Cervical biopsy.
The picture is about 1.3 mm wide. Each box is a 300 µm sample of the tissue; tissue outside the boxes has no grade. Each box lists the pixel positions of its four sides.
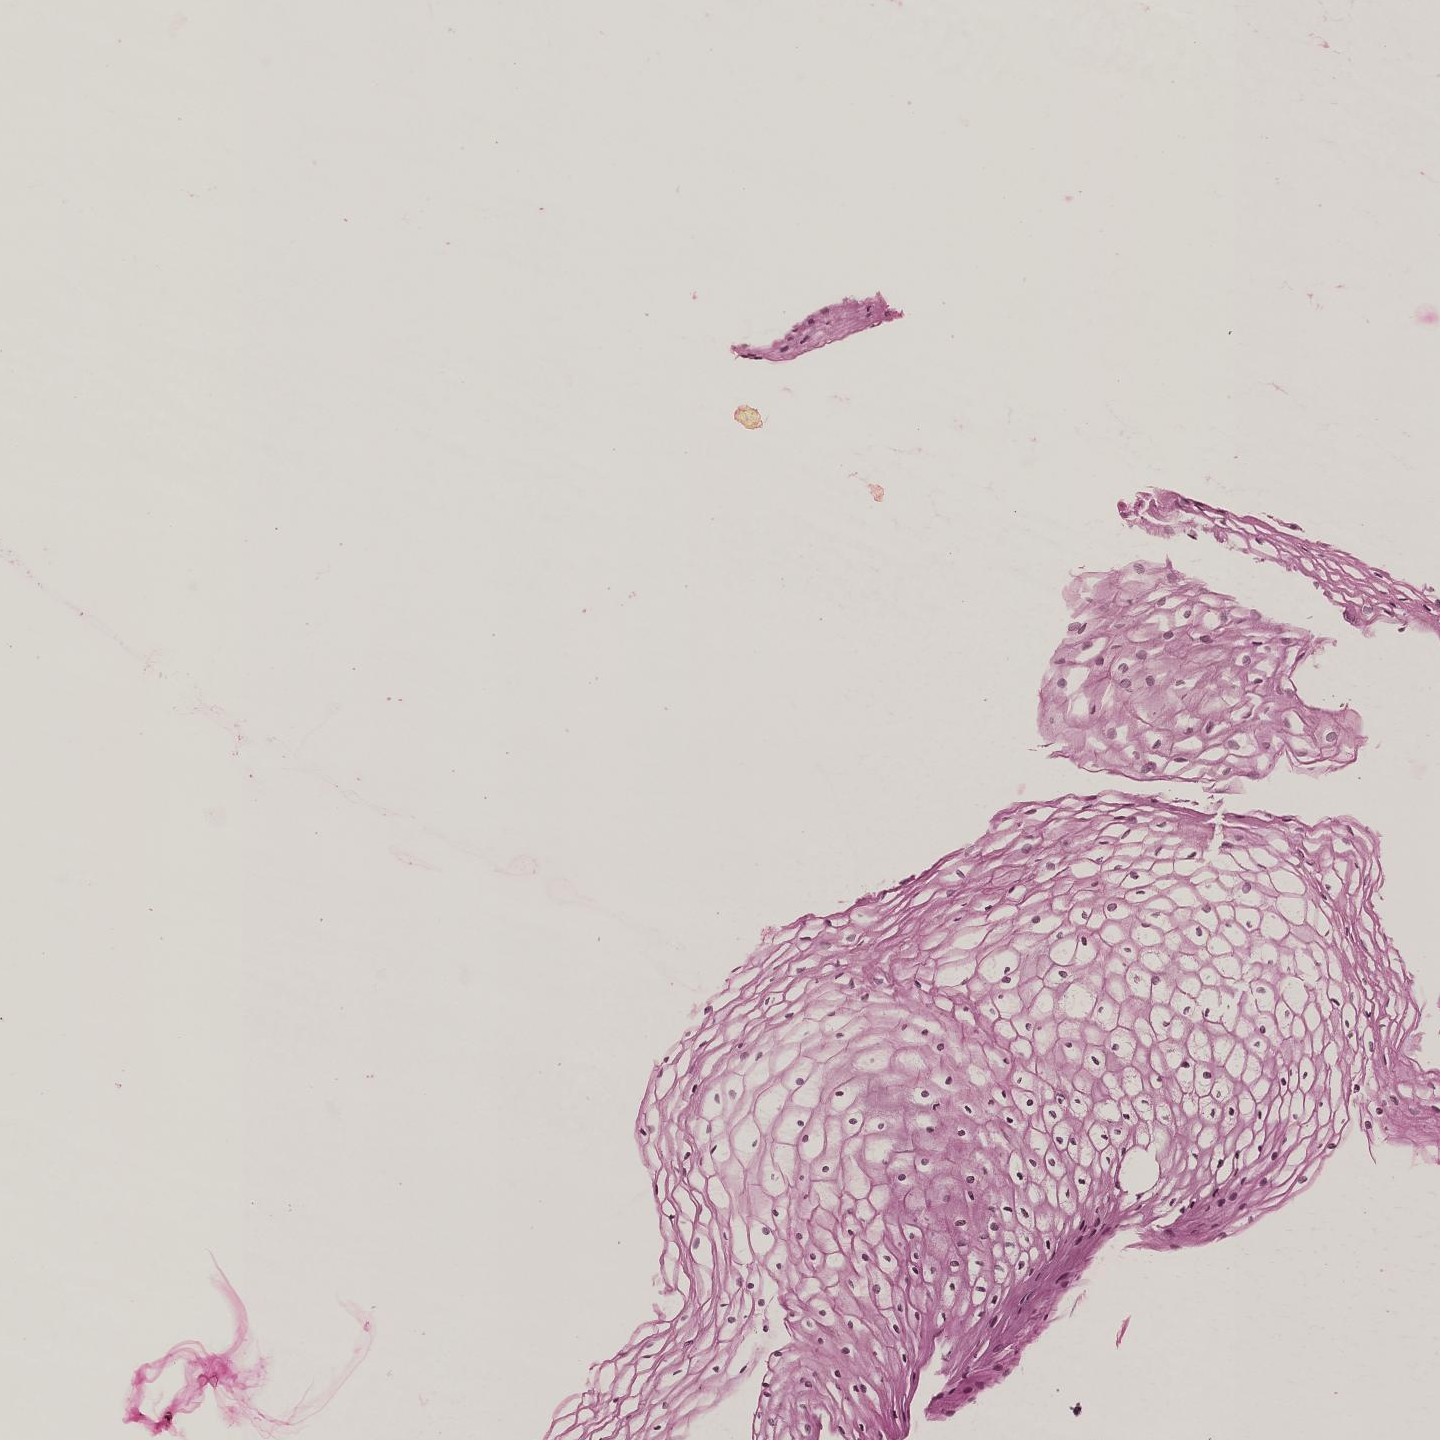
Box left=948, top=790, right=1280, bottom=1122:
Benign (normal or subnormal).